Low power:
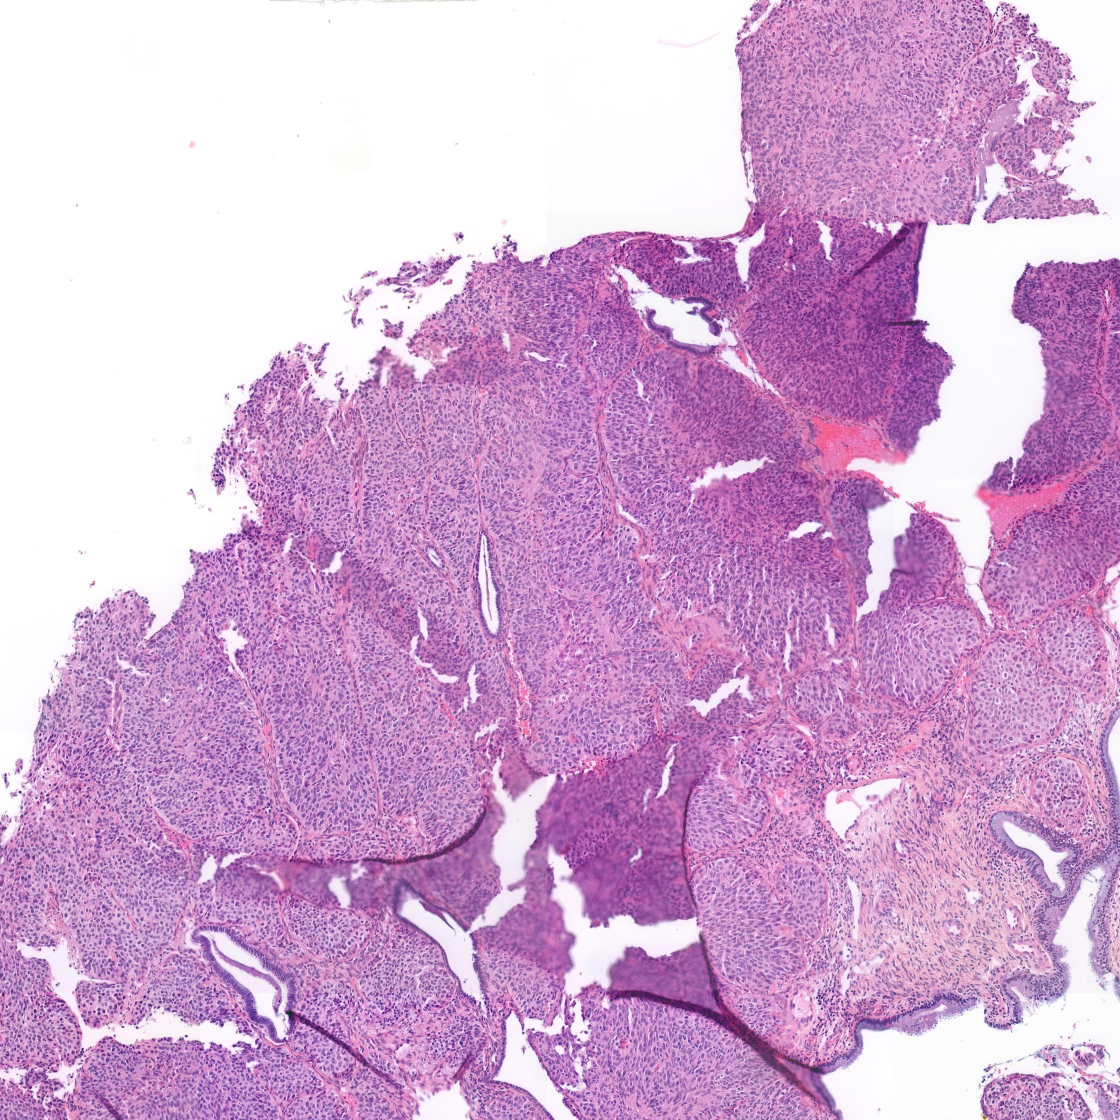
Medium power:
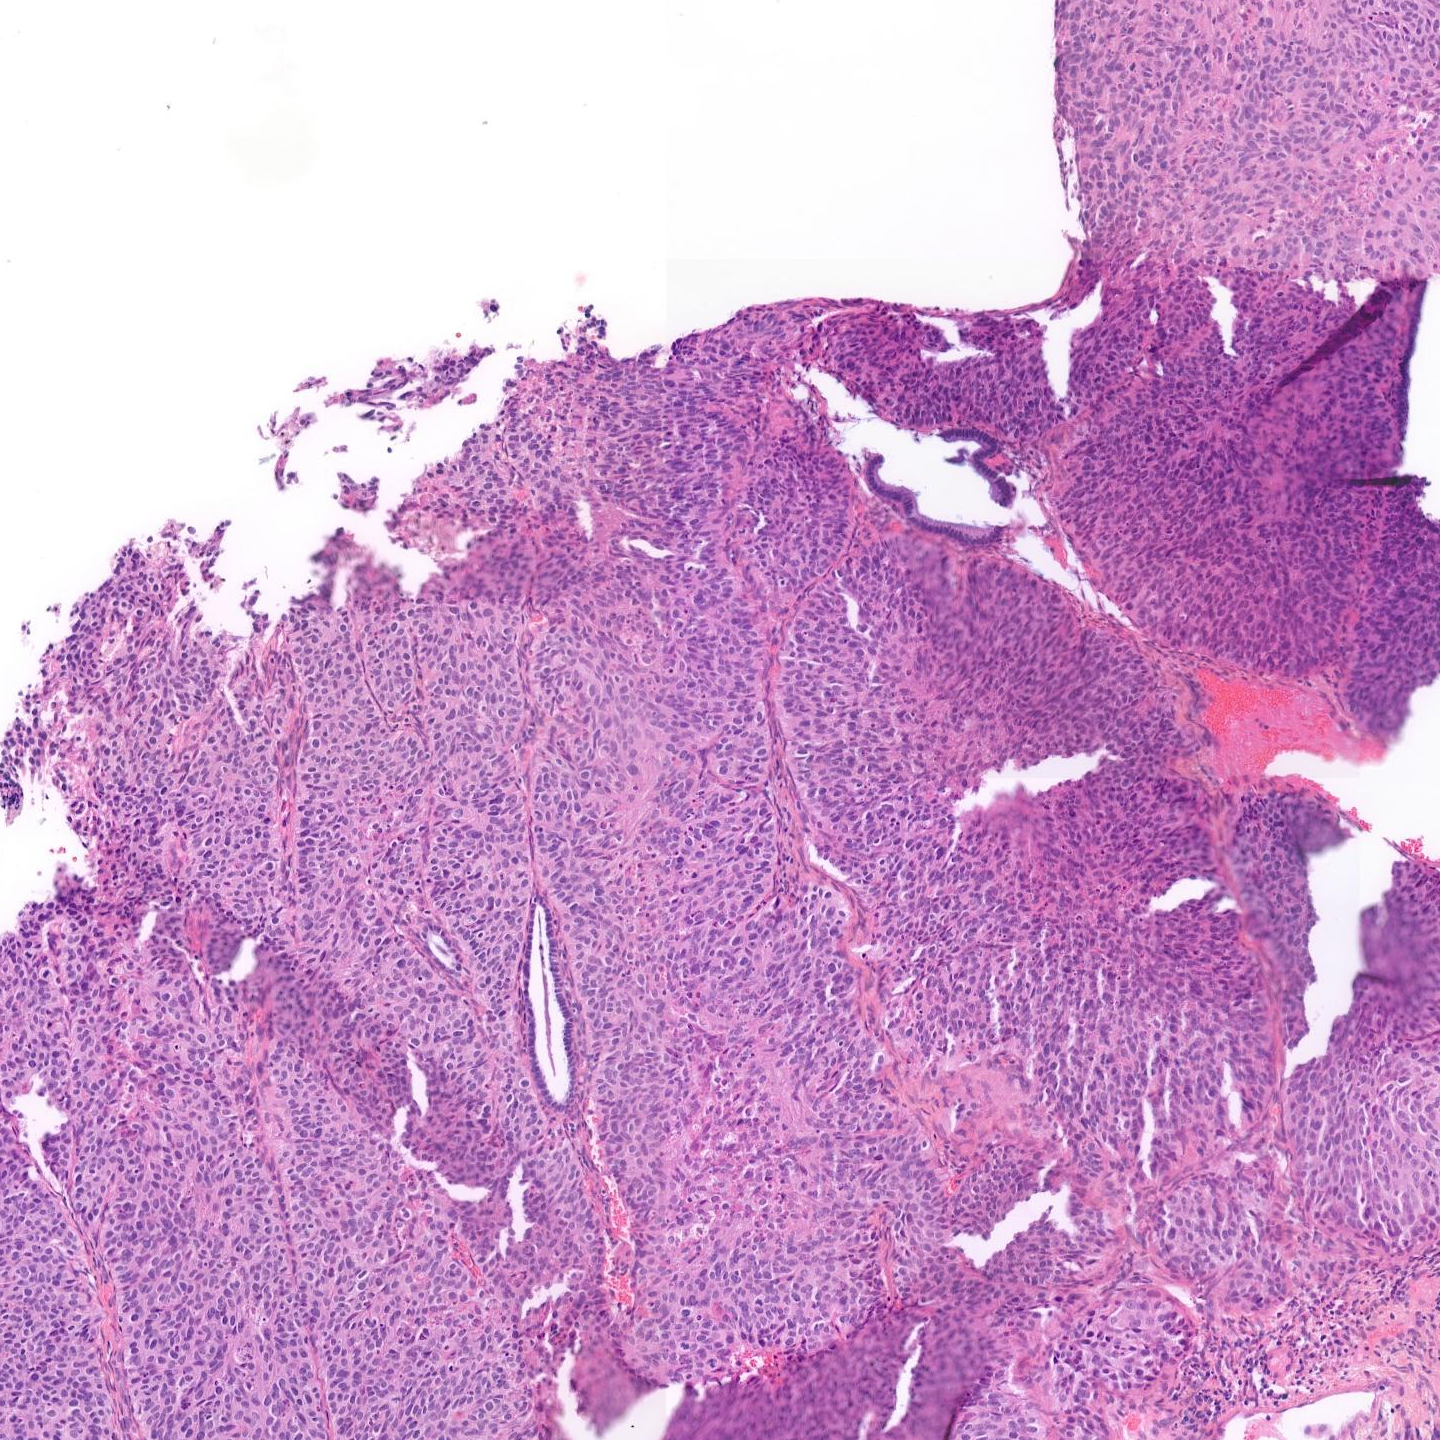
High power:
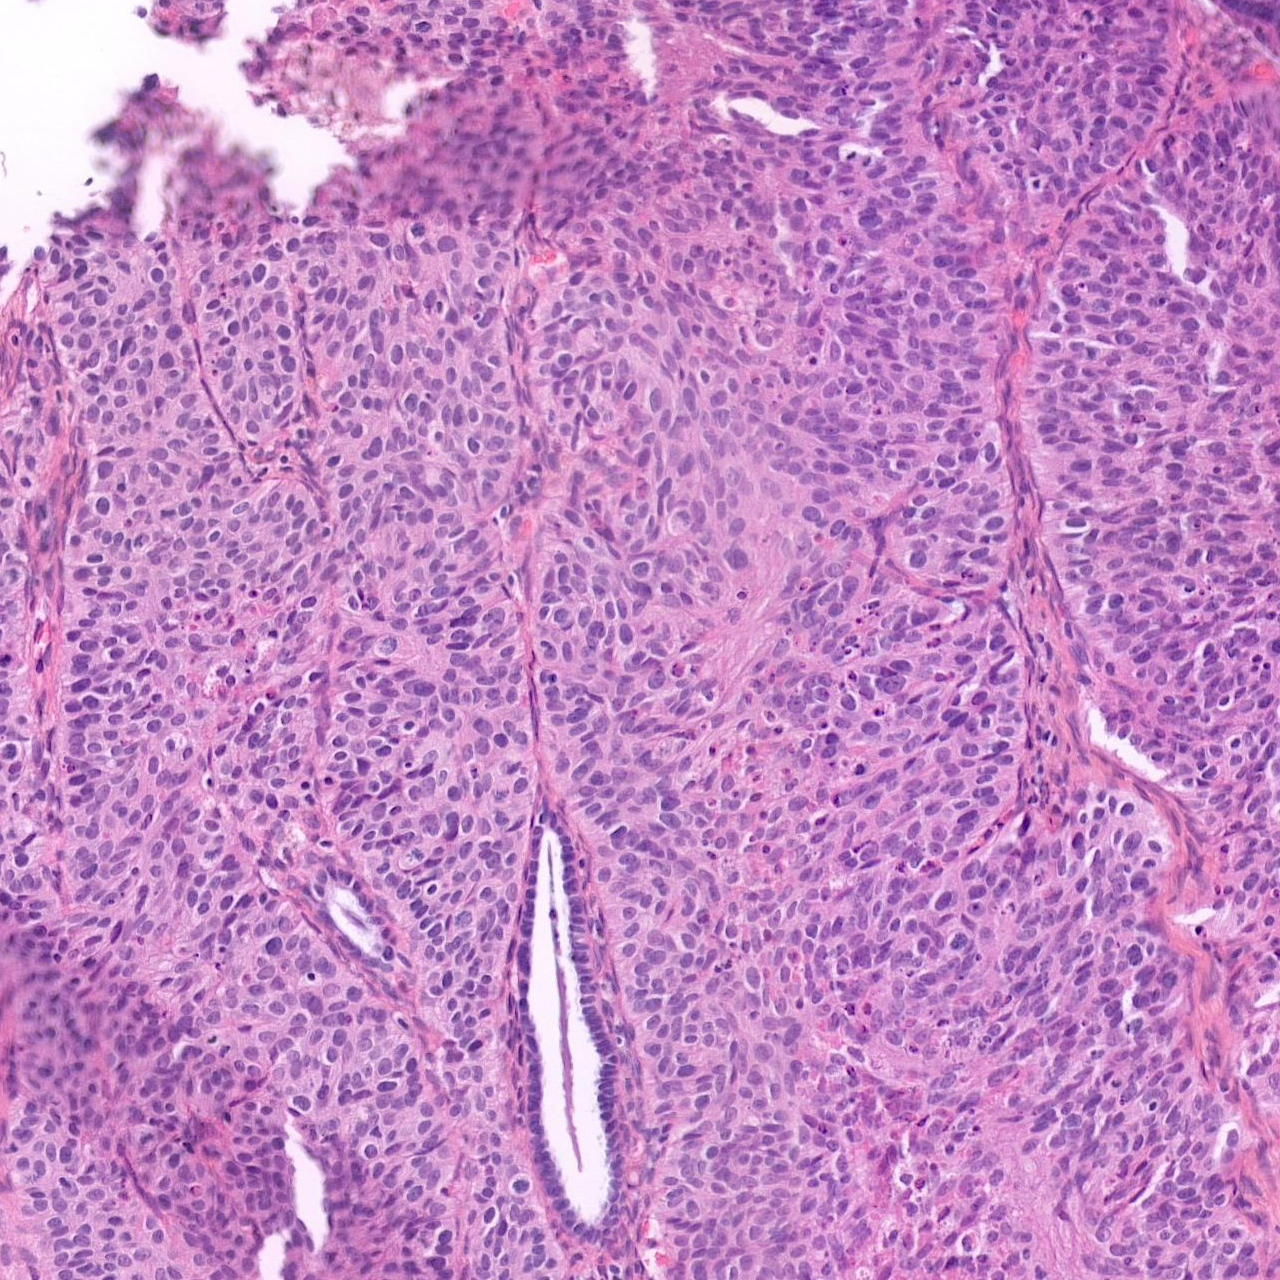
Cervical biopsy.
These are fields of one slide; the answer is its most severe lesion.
Slide grade: invasive squamous carcinoma.